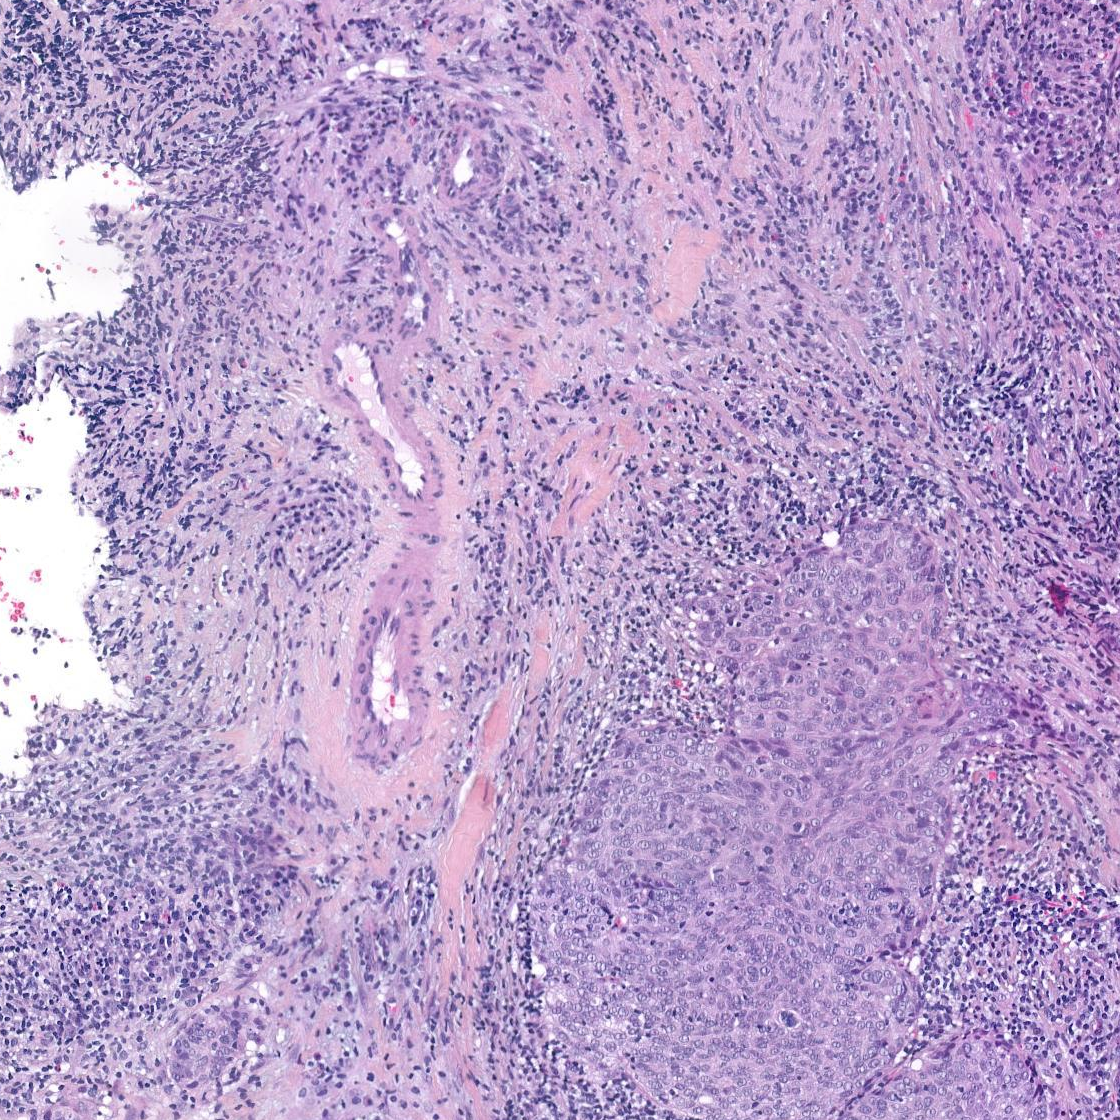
Biopsy of the uterine cervix.
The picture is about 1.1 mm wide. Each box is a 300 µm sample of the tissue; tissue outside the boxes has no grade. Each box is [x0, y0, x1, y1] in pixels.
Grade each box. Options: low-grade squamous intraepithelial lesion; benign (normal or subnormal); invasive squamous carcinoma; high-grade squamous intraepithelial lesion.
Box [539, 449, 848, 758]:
Invasive squamous carcinoma.